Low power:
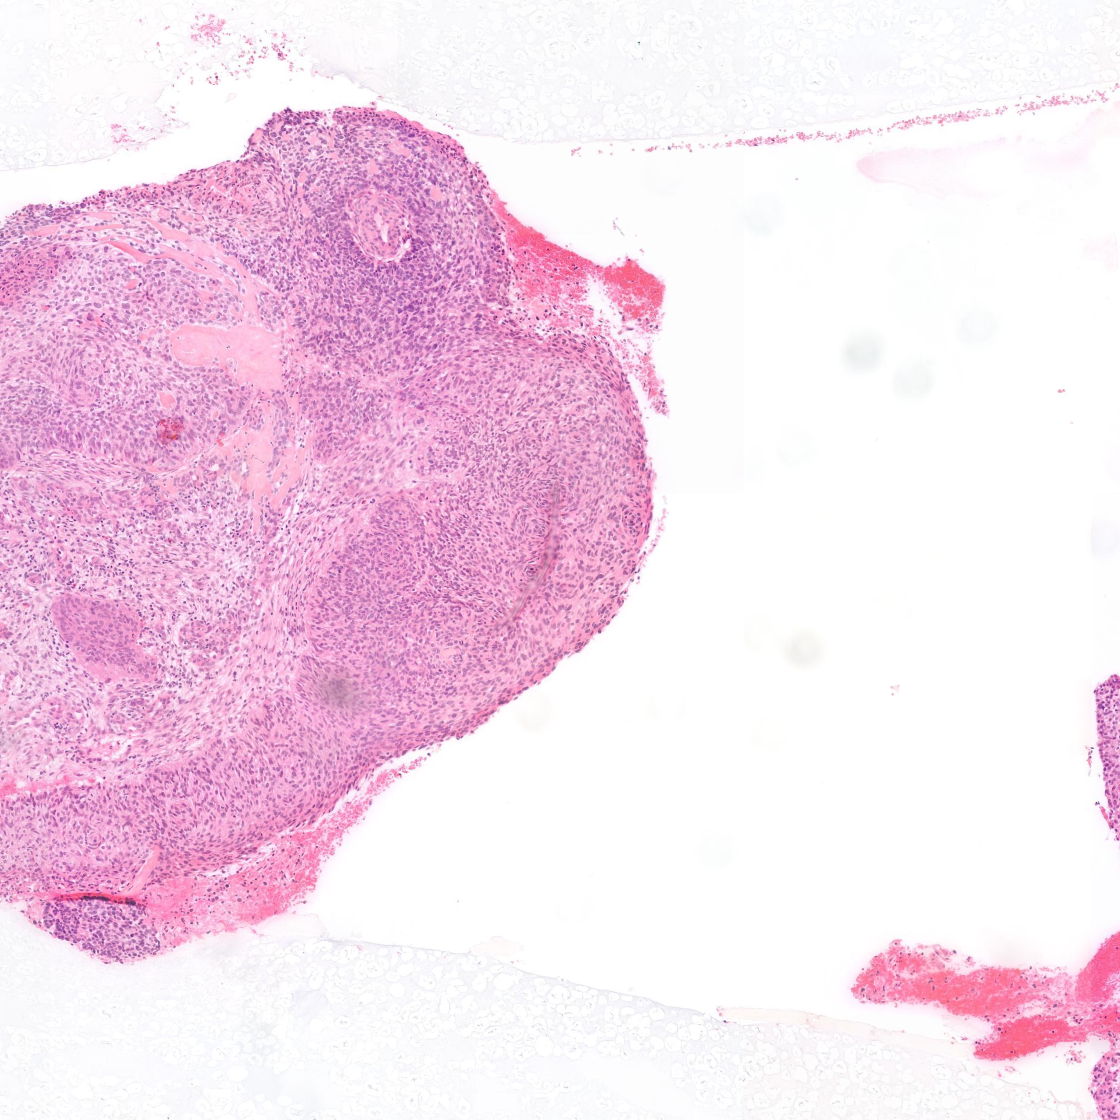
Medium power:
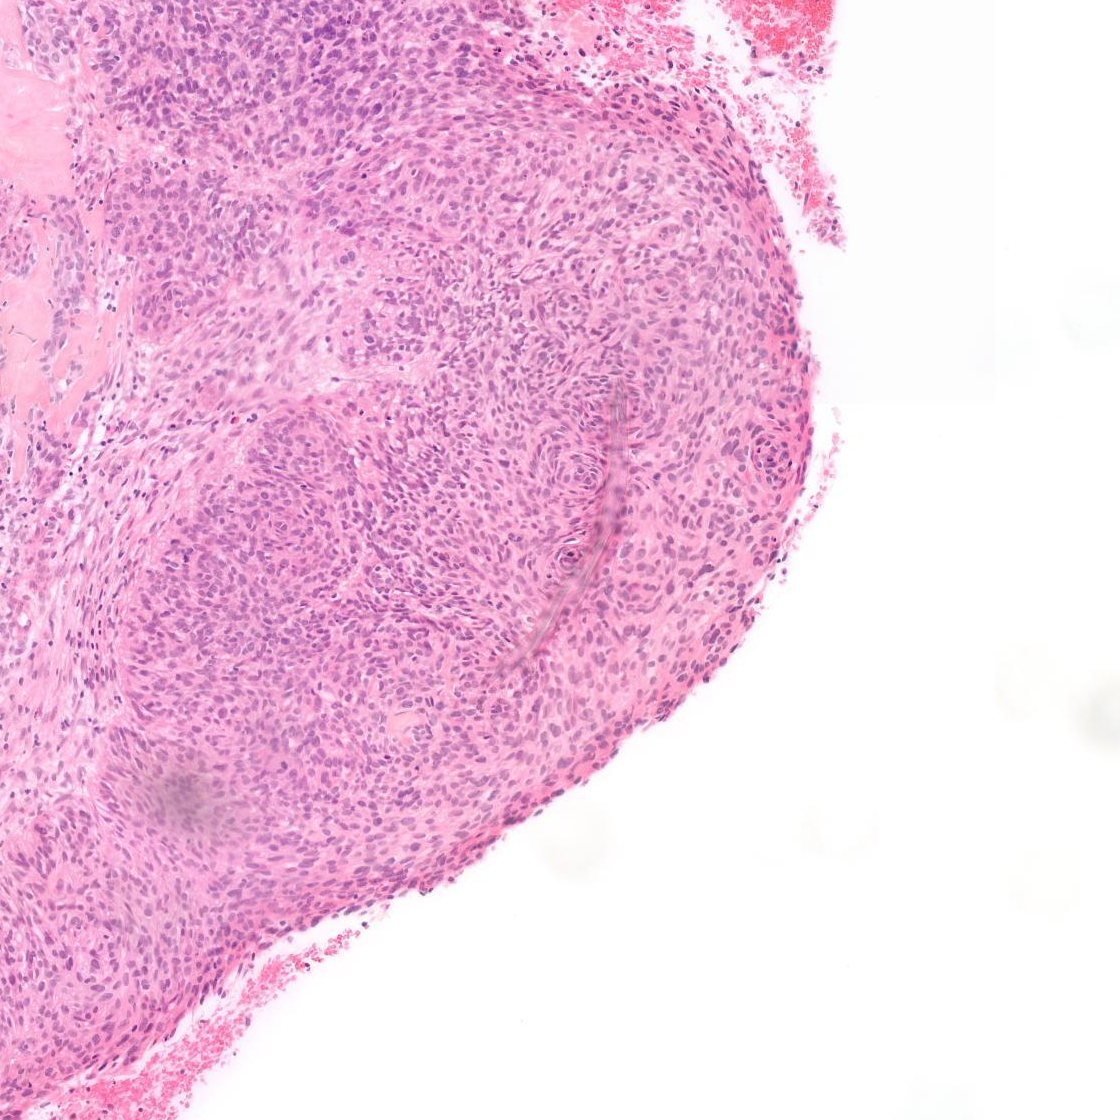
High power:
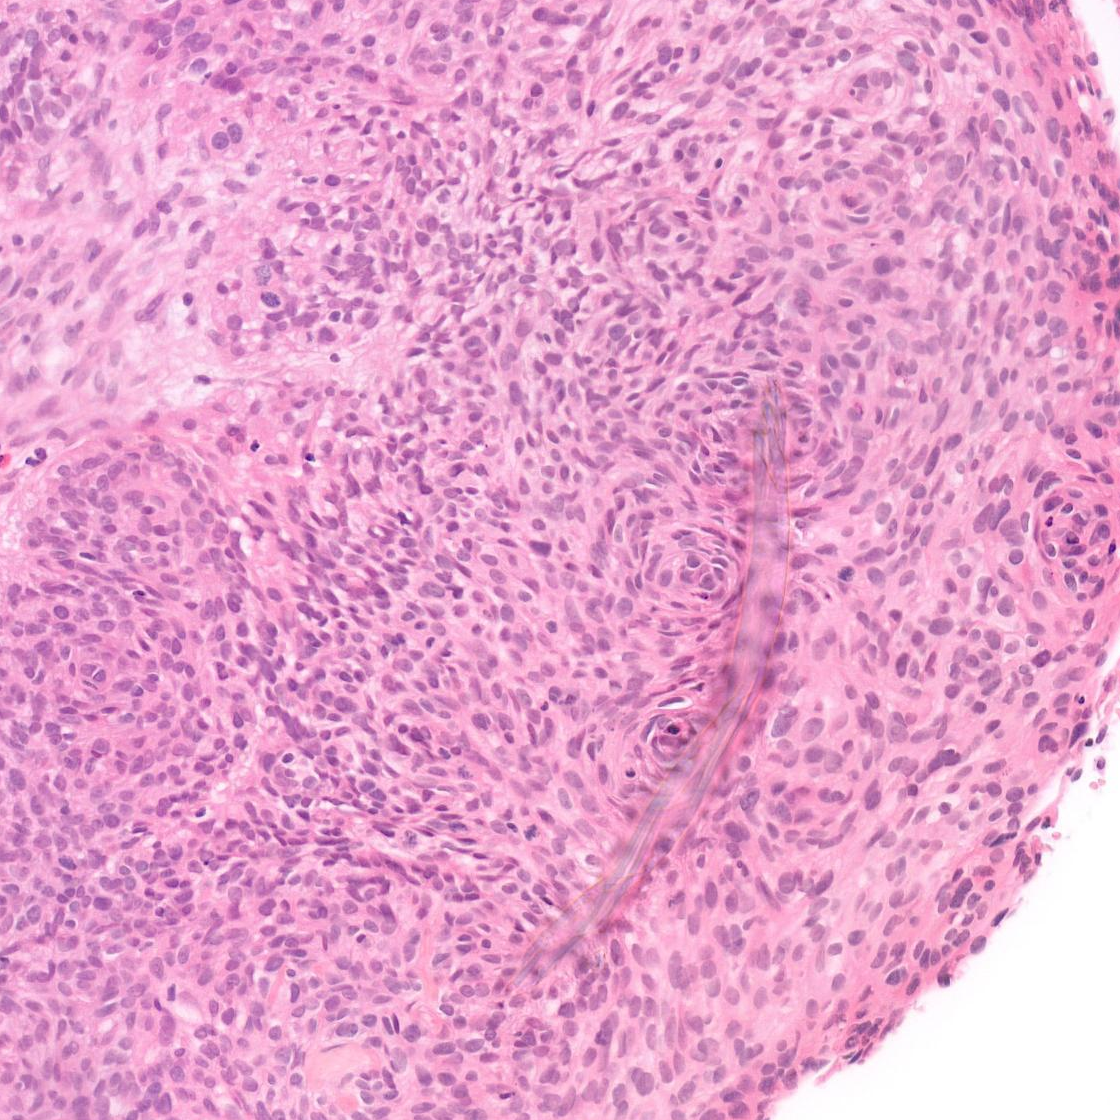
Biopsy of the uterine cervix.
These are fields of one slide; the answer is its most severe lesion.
Invasive cancer (squamous carcinoma).